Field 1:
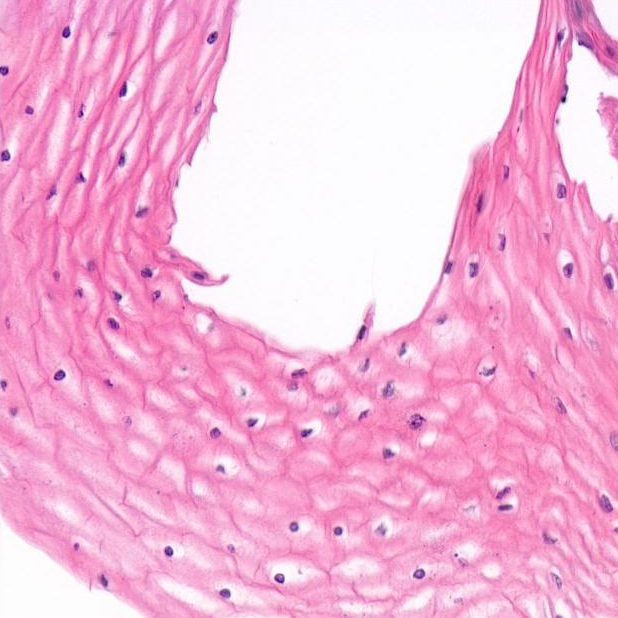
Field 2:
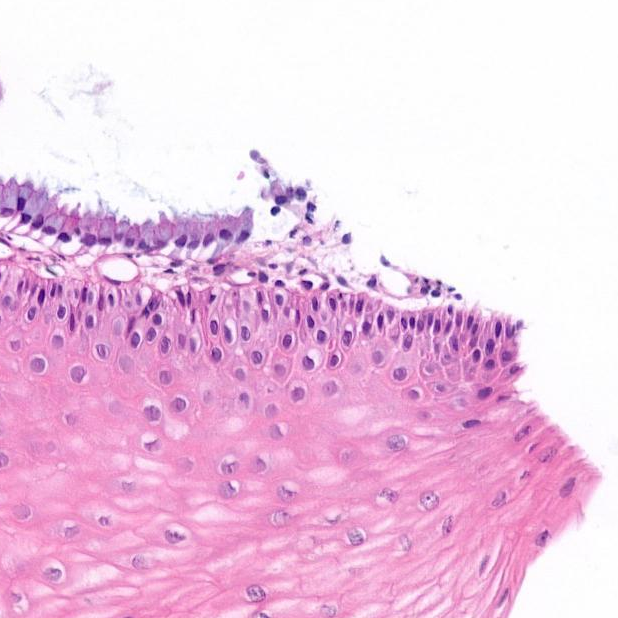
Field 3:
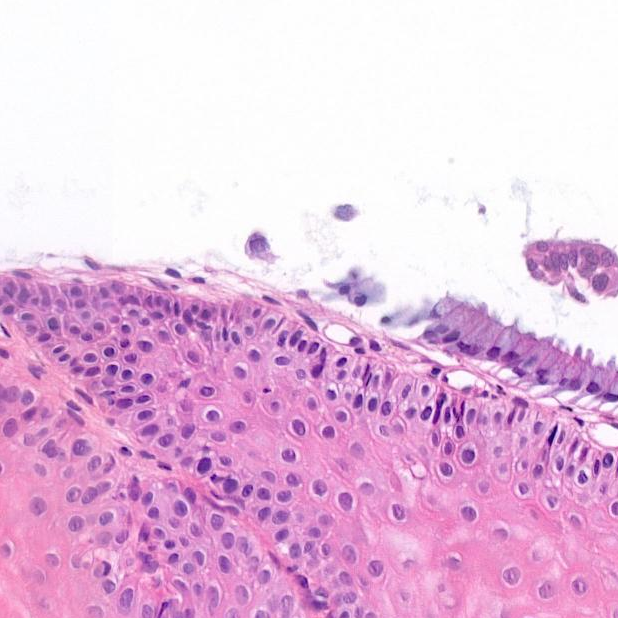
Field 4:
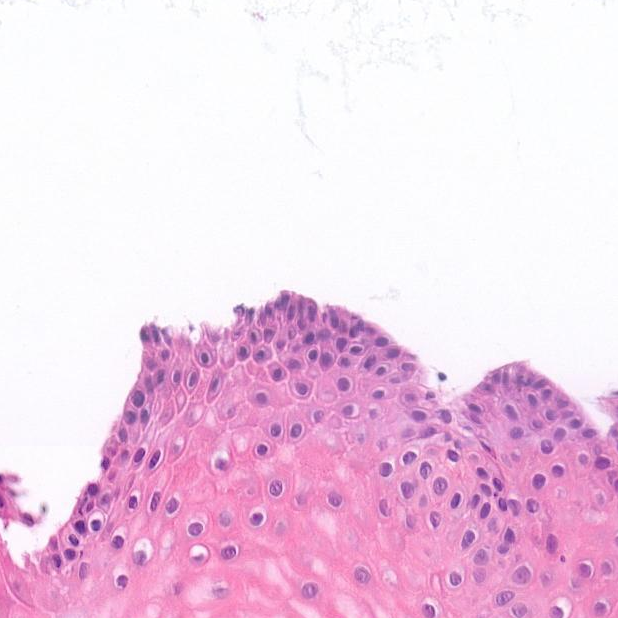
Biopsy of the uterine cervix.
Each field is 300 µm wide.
Field 1: benign.
Field 2: benign.
Field 3: benign.
Field 4: benign.